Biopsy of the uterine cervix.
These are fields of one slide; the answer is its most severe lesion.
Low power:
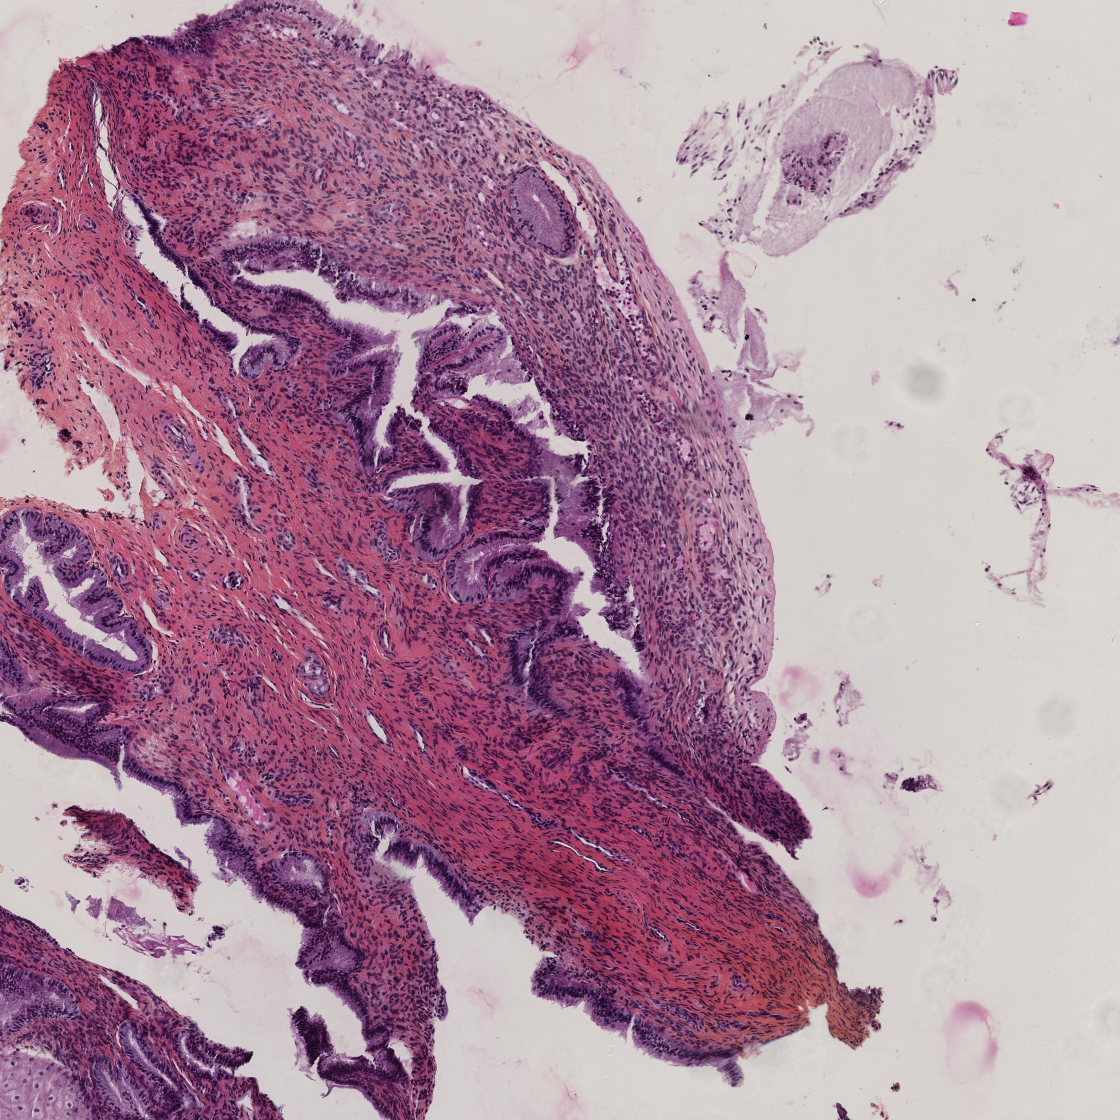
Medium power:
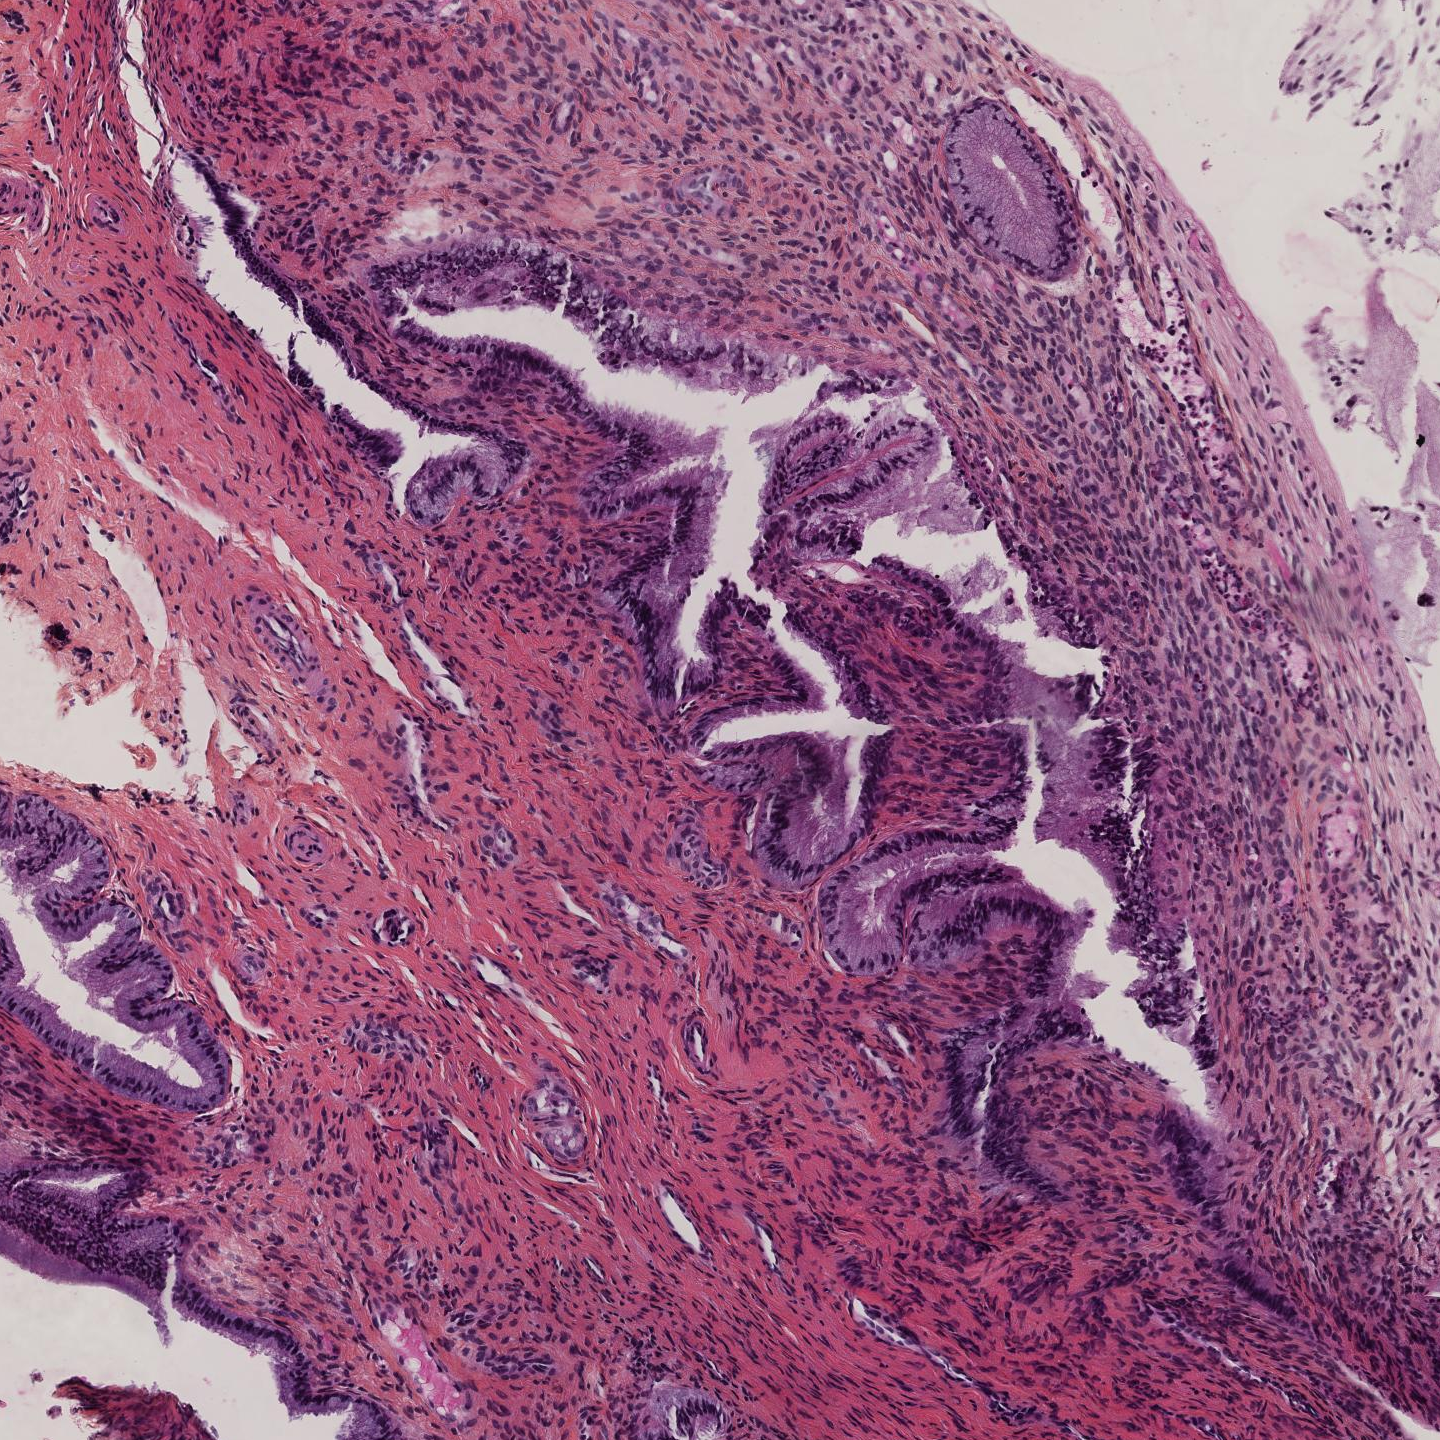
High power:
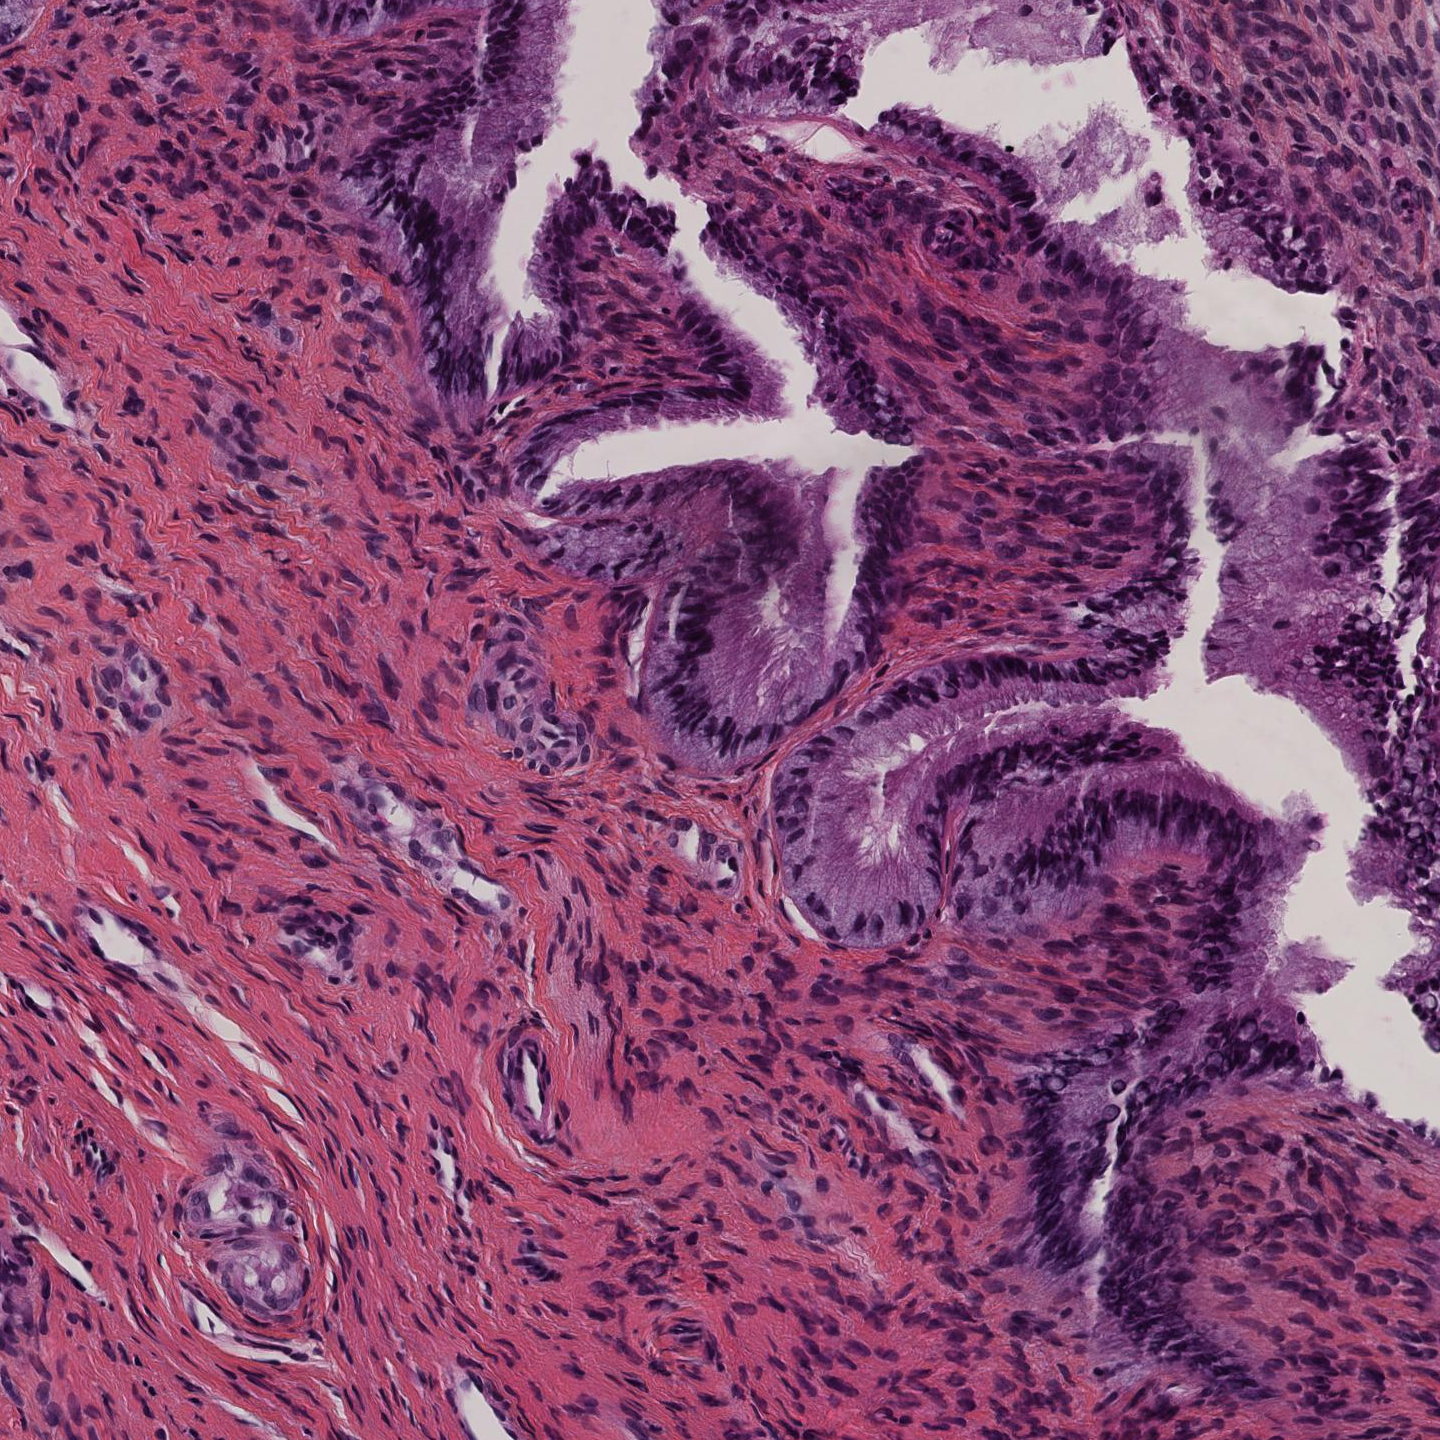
Benign (normal or subnormal).